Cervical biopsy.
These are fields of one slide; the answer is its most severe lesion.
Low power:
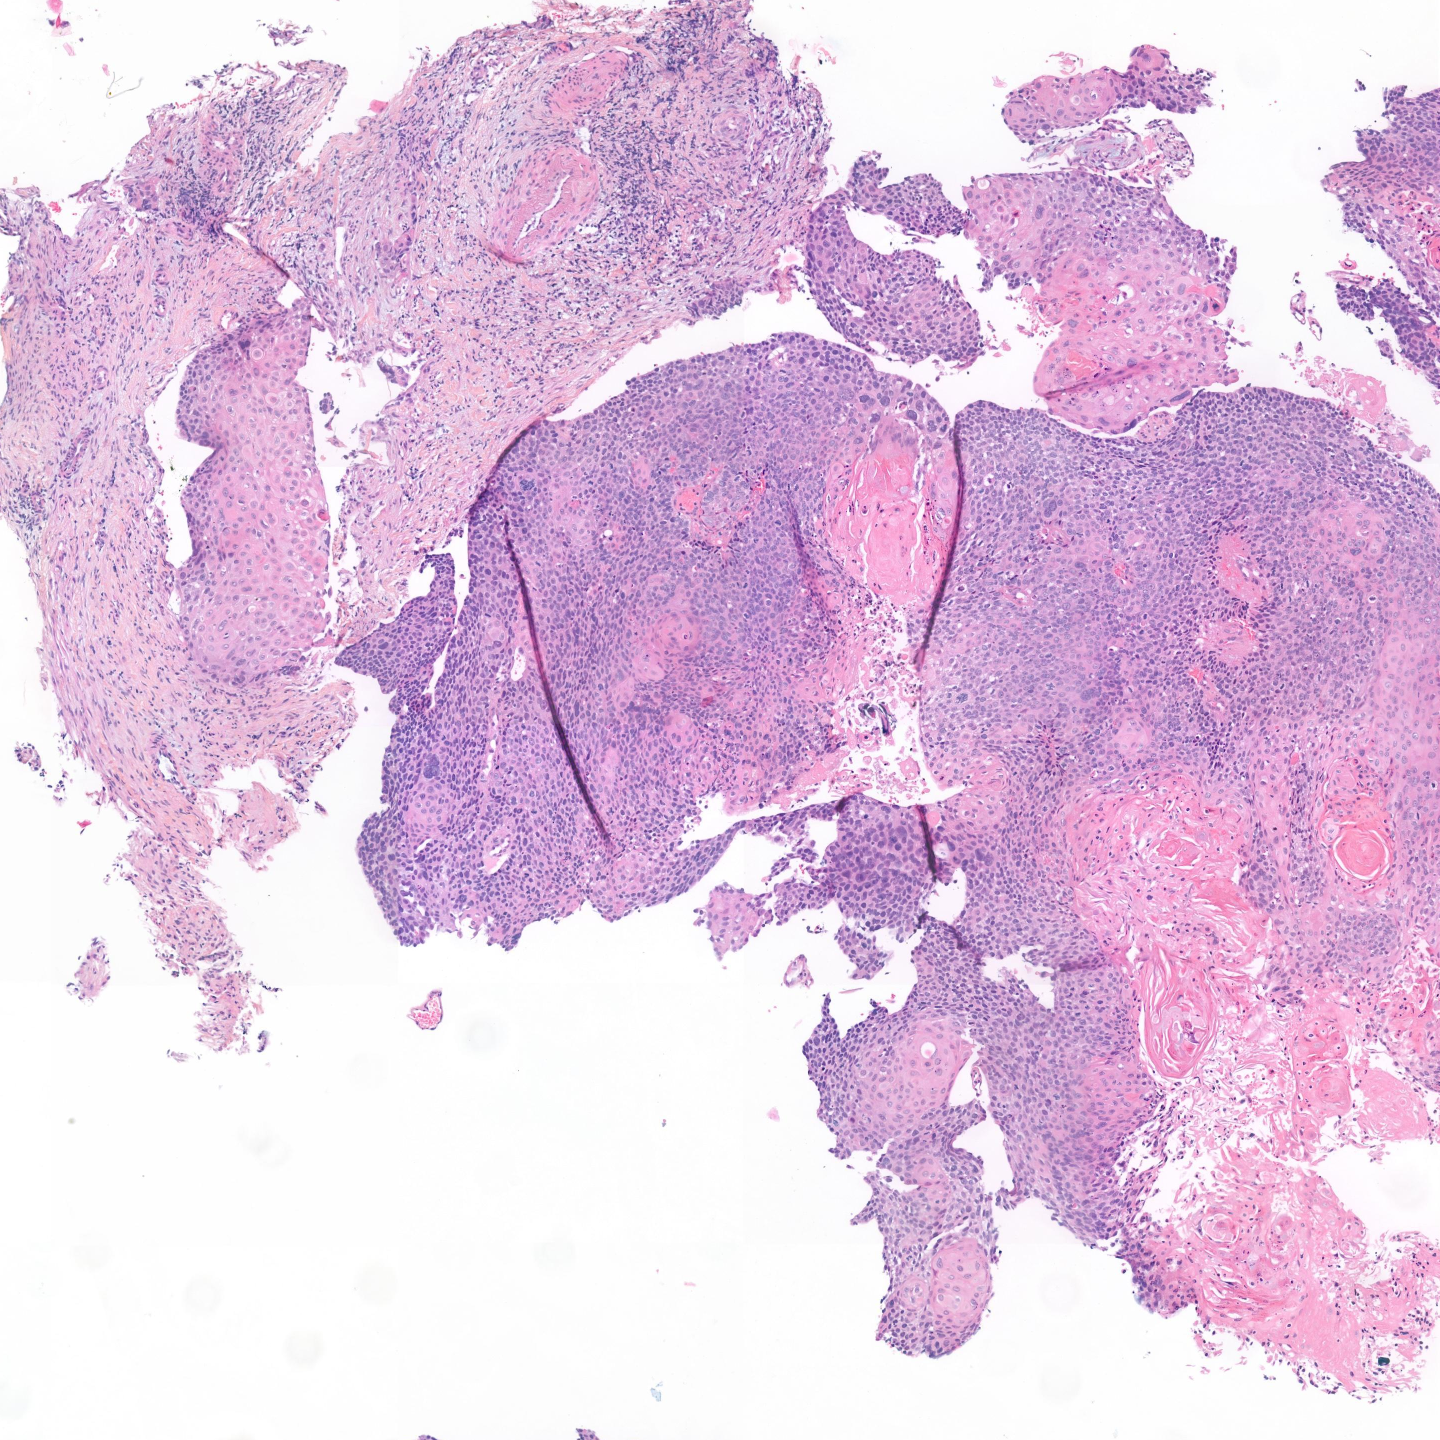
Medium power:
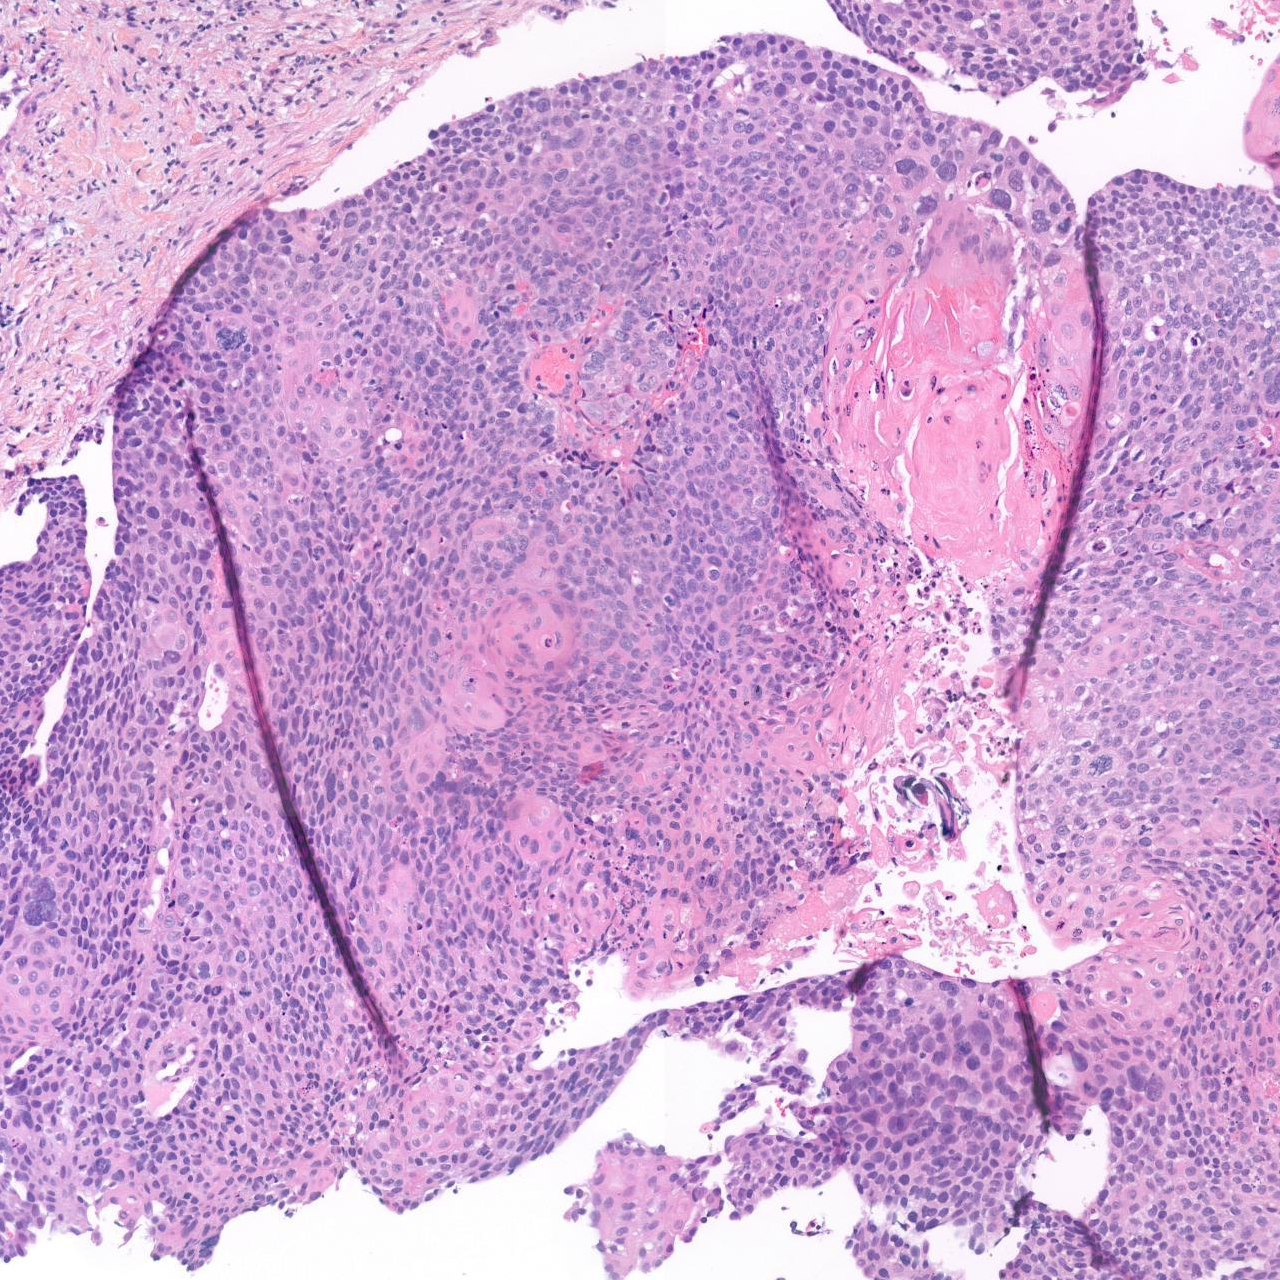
Most severe finding on the slide: invasive squamous carcinoma.